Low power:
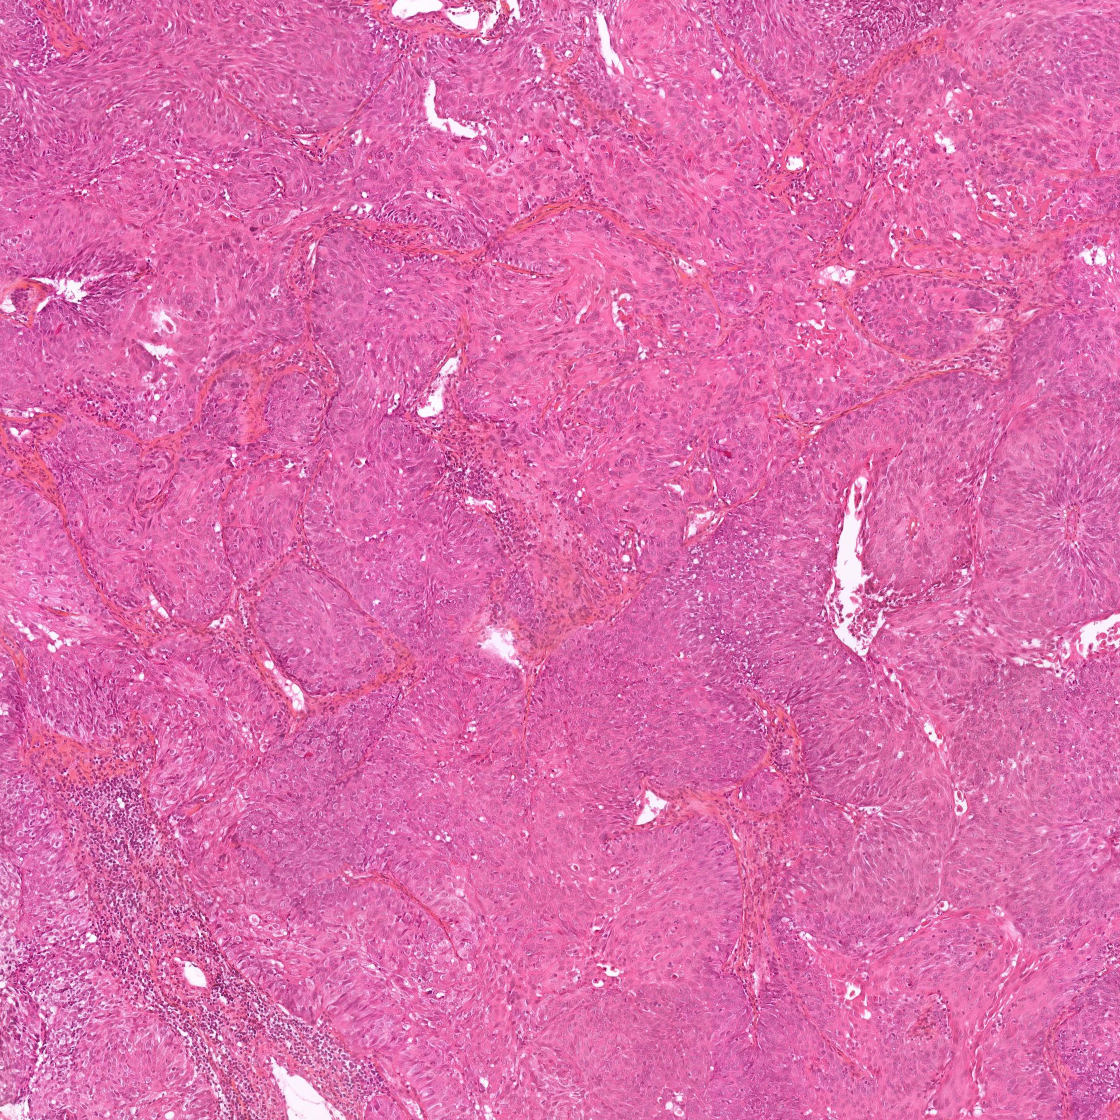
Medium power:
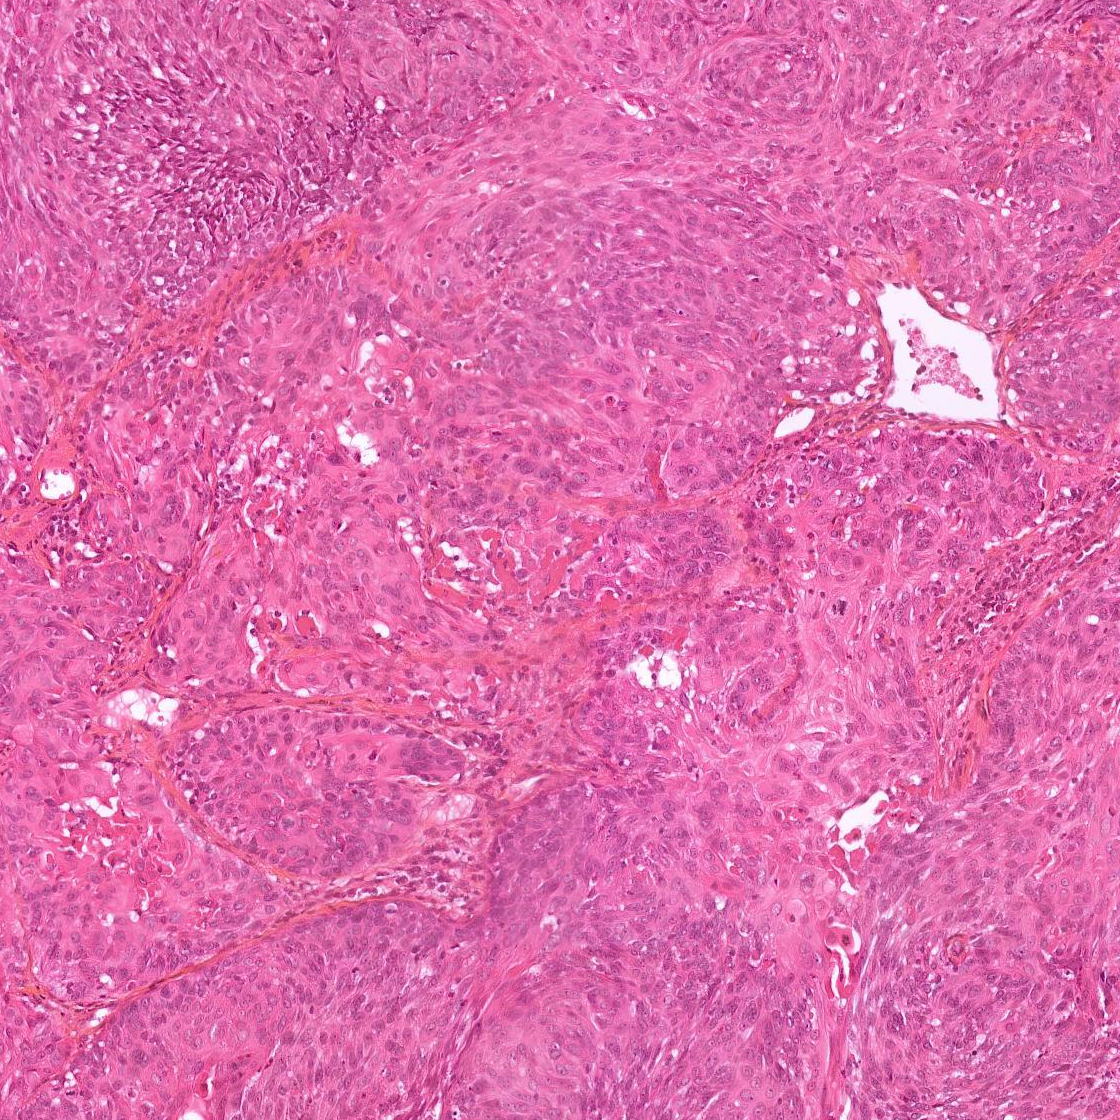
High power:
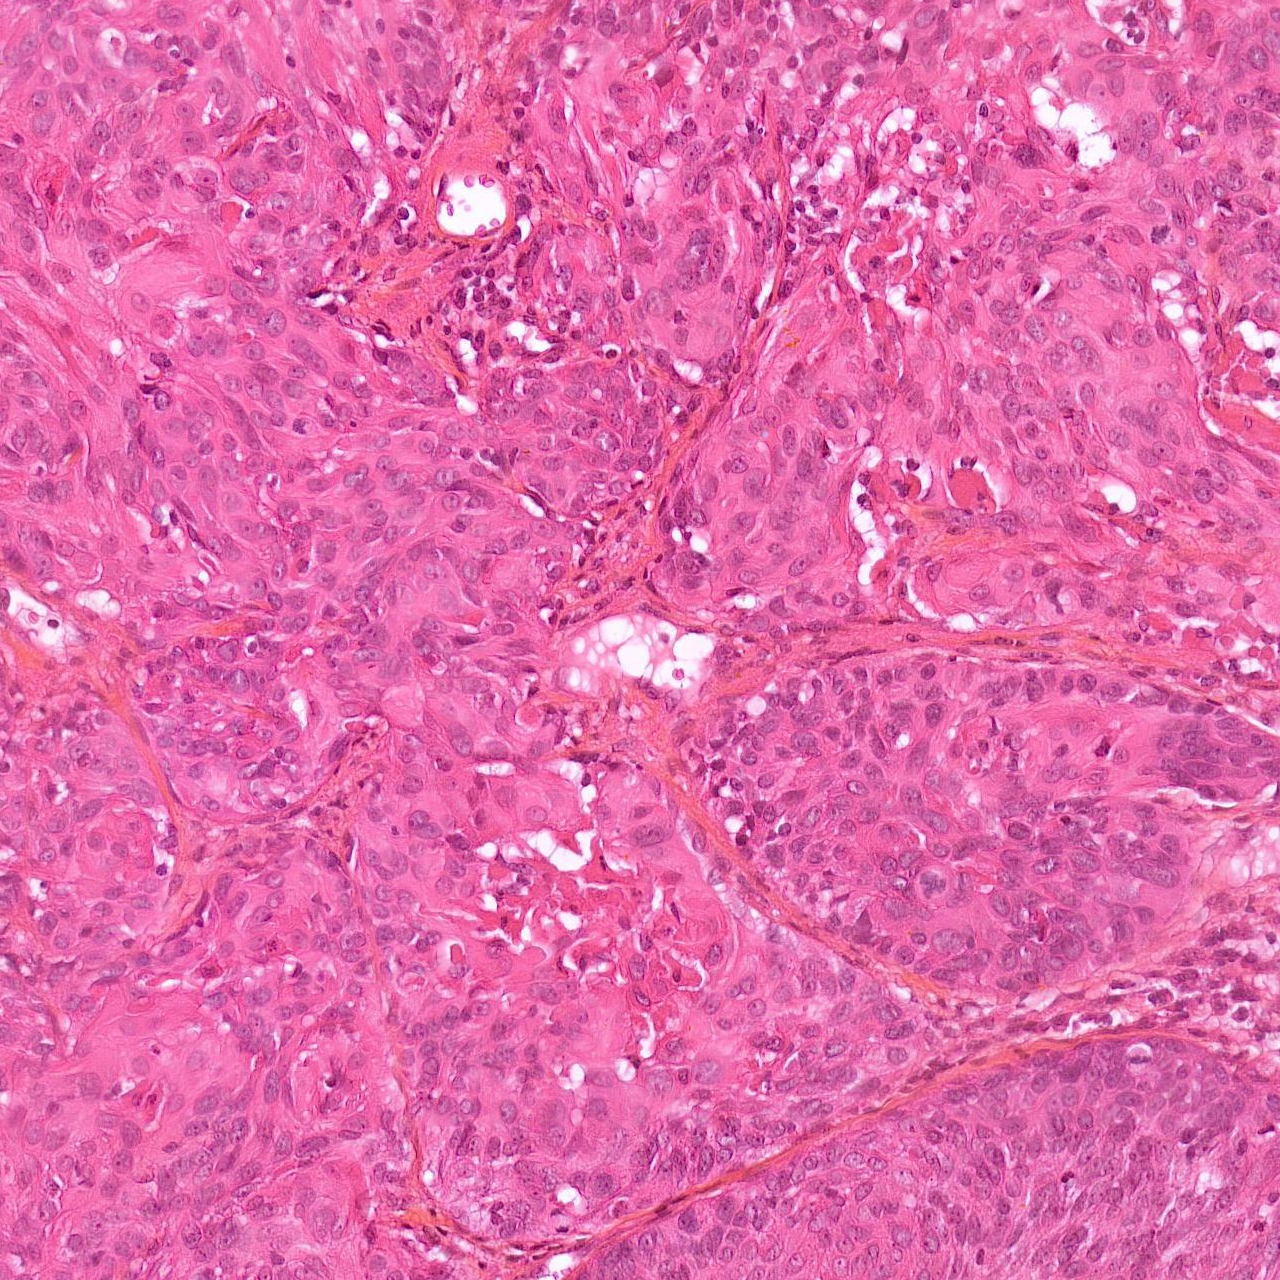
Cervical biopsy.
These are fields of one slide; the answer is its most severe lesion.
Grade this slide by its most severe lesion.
Slide grade: invasive squamous carcinoma.